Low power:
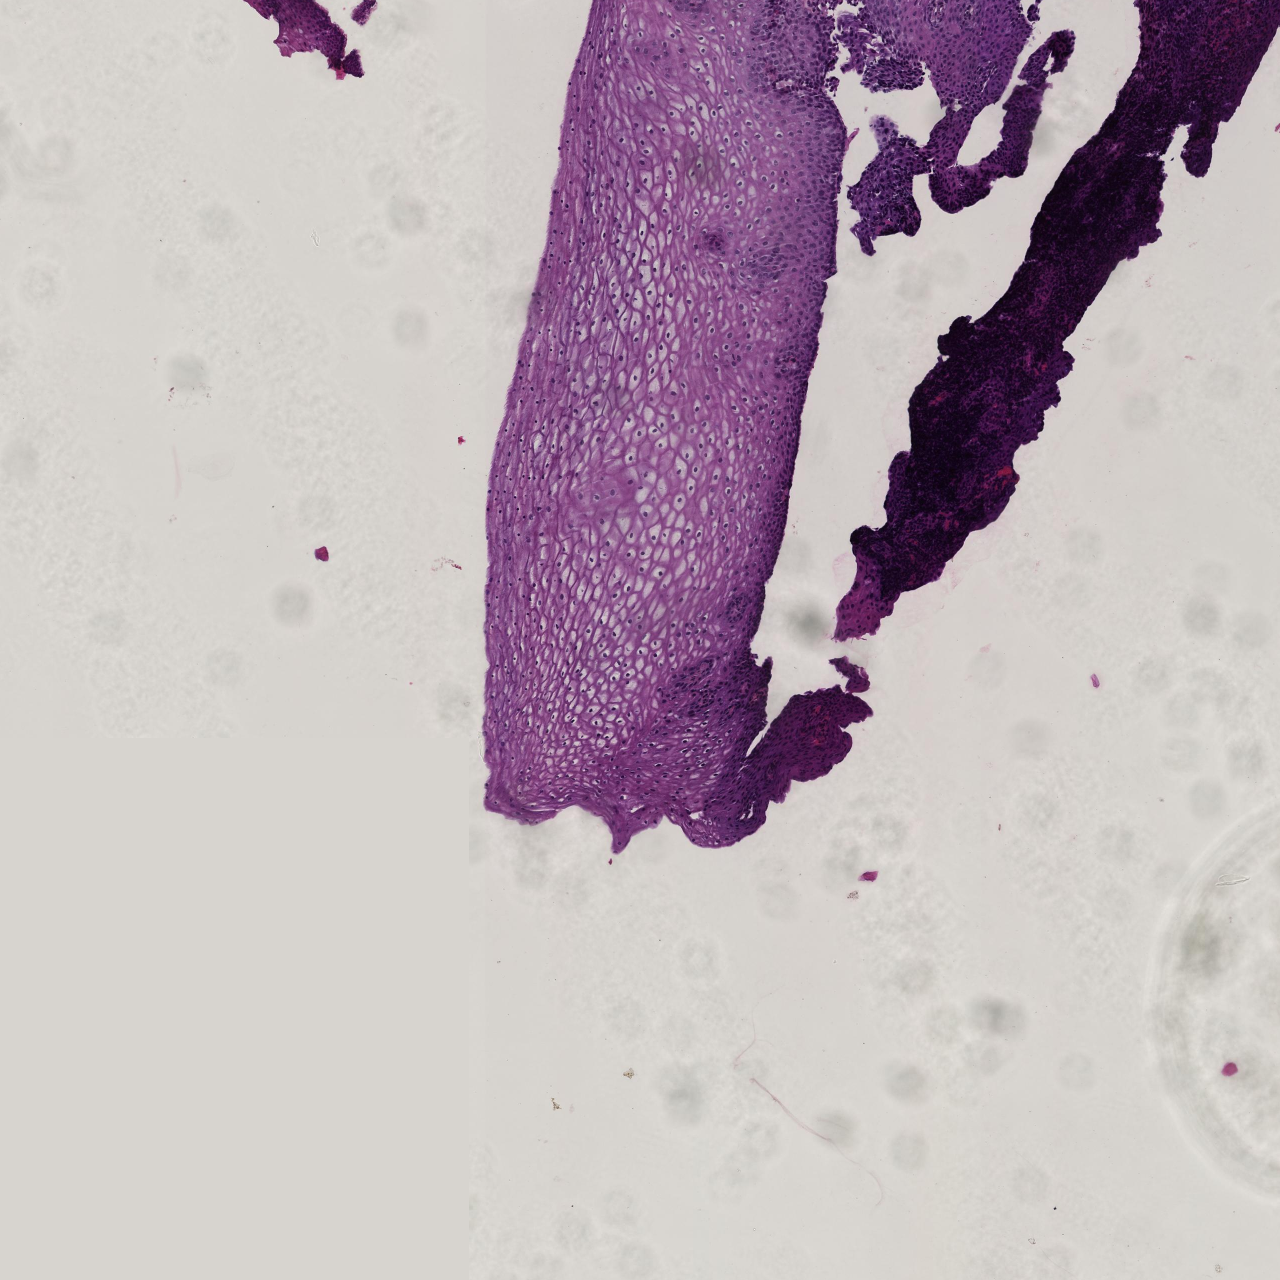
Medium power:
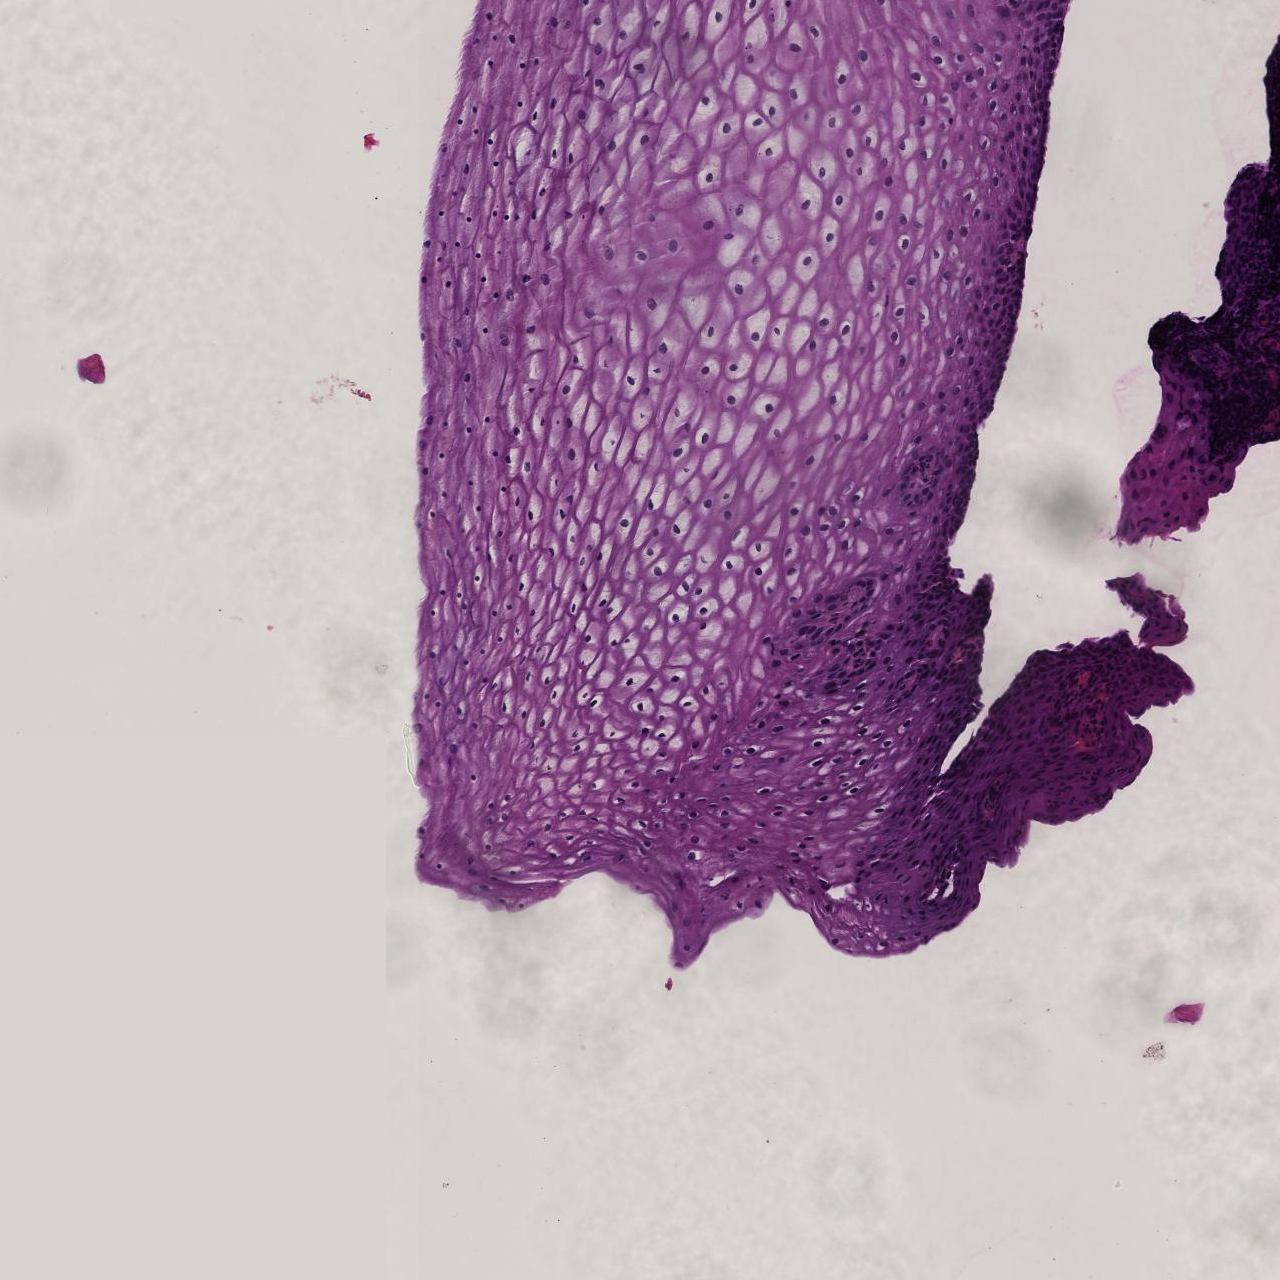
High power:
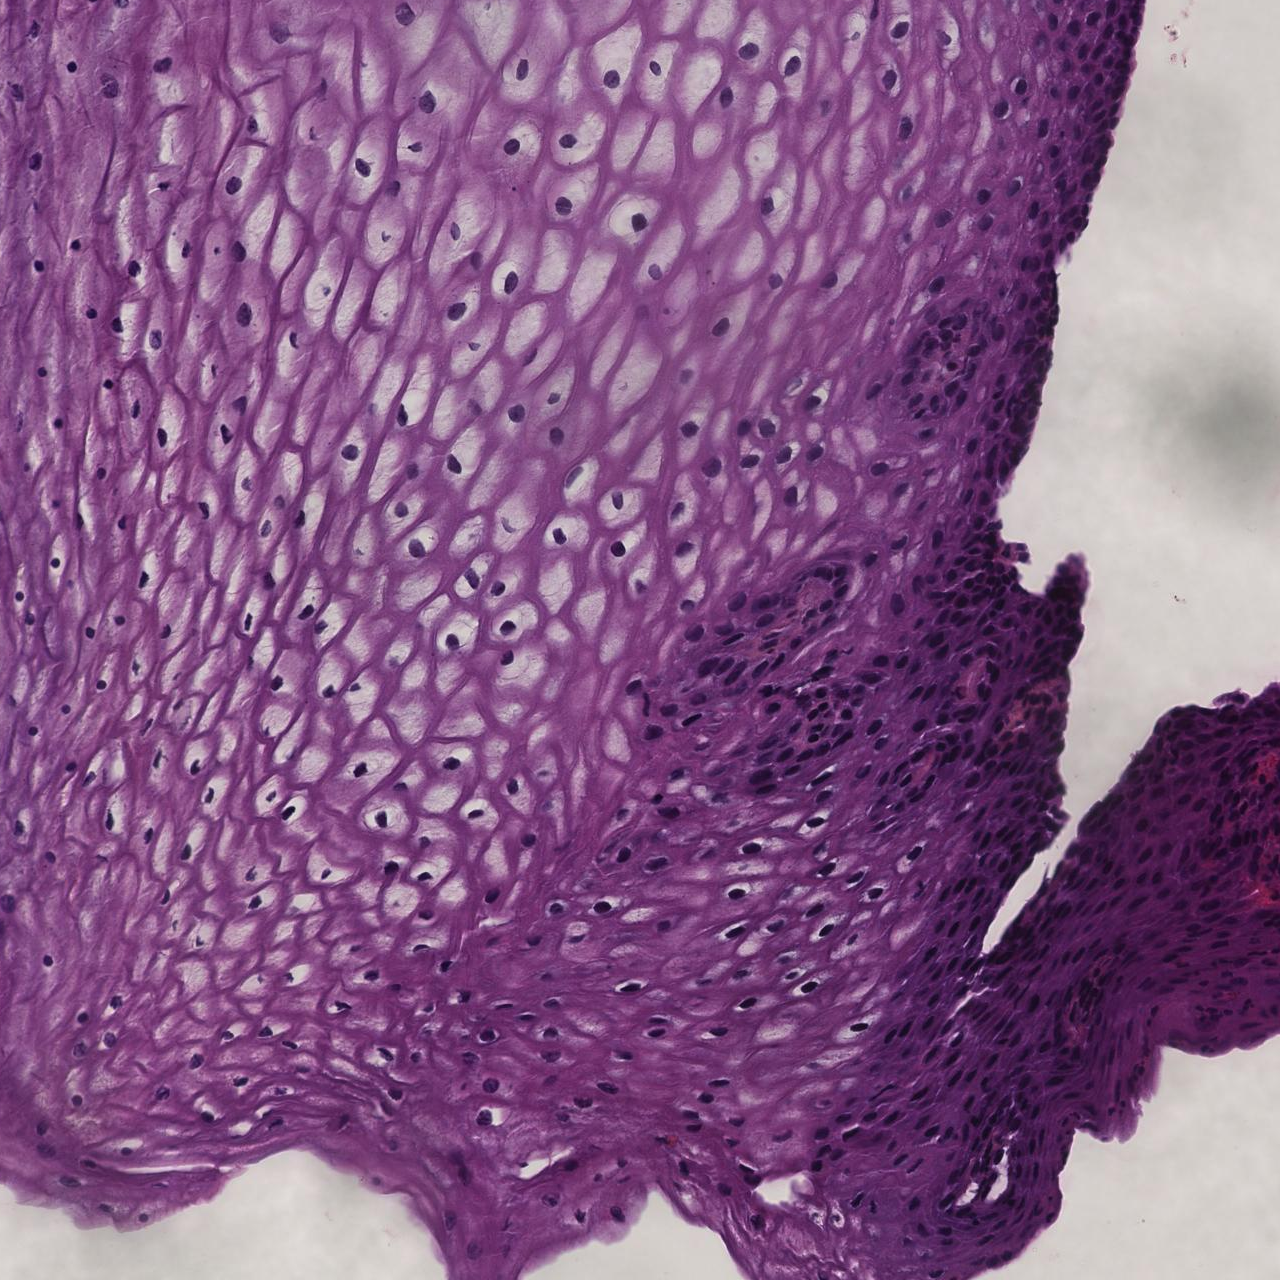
Cervical biopsy.
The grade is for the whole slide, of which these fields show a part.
Most severe finding on the slide: benign.